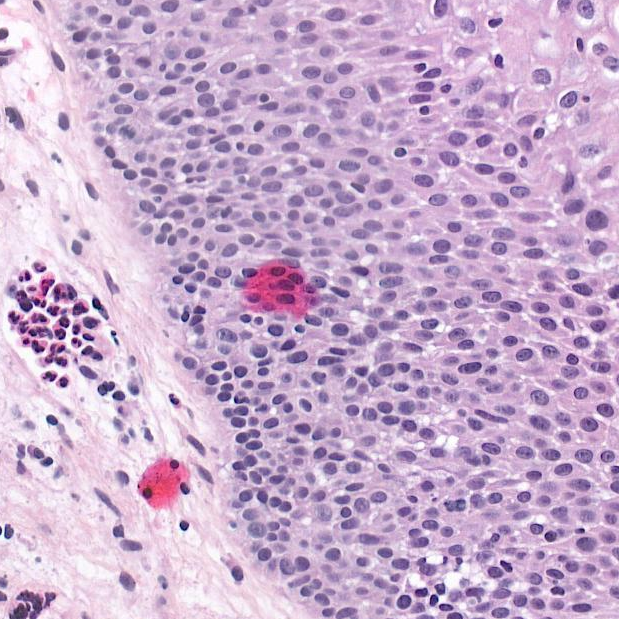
Biopsy of the uterine cervix.
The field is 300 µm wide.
Benign (normal or subnormal).